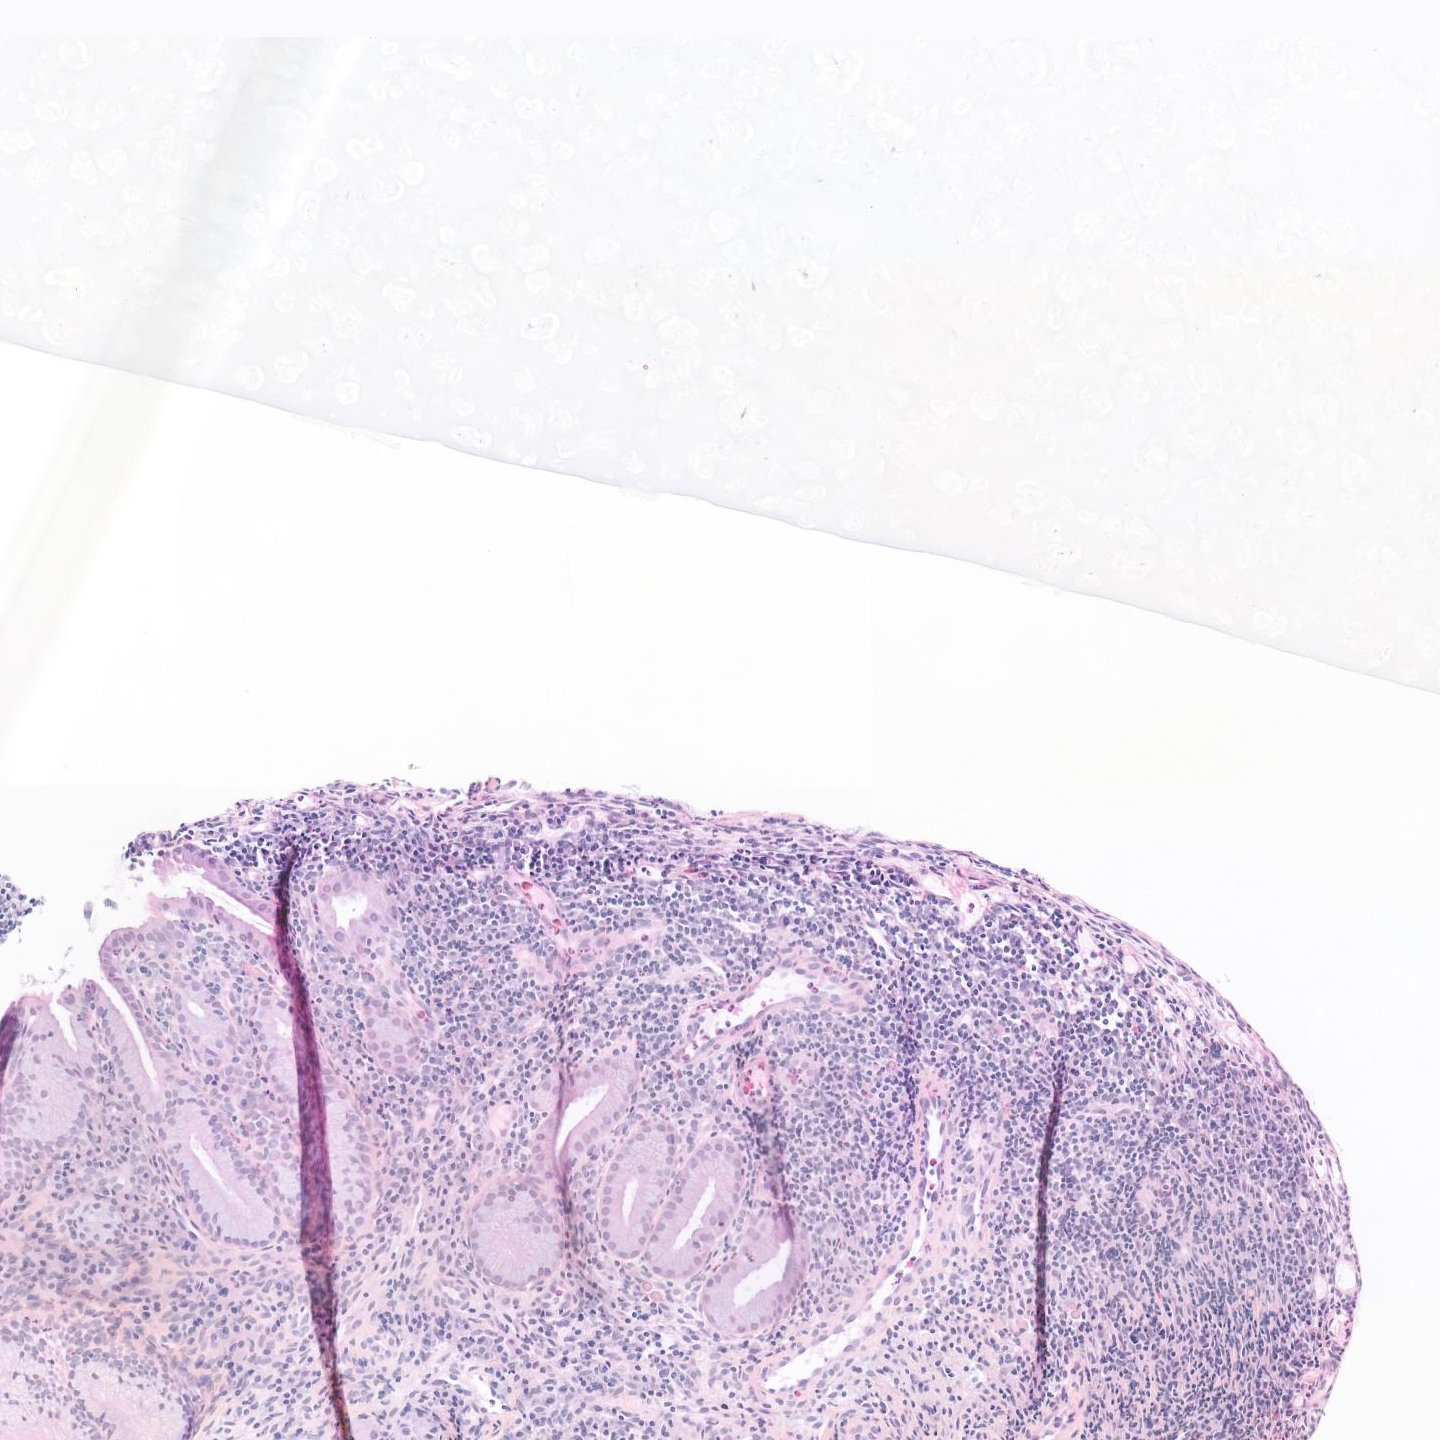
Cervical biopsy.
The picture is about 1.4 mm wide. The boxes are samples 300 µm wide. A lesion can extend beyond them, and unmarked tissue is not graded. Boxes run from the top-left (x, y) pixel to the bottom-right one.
Benign: (311, 676) to (620, 985); (765, 720) to (1074, 1029)